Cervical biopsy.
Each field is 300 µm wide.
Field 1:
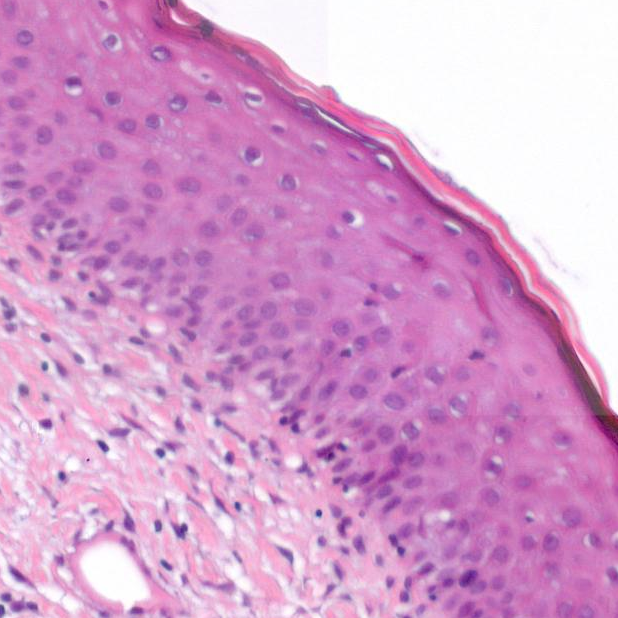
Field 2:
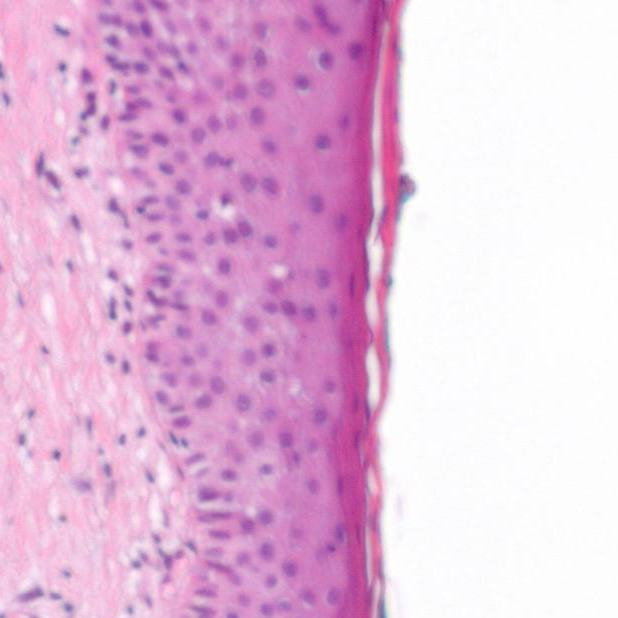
Field 1: benign.
Field 2: benign.